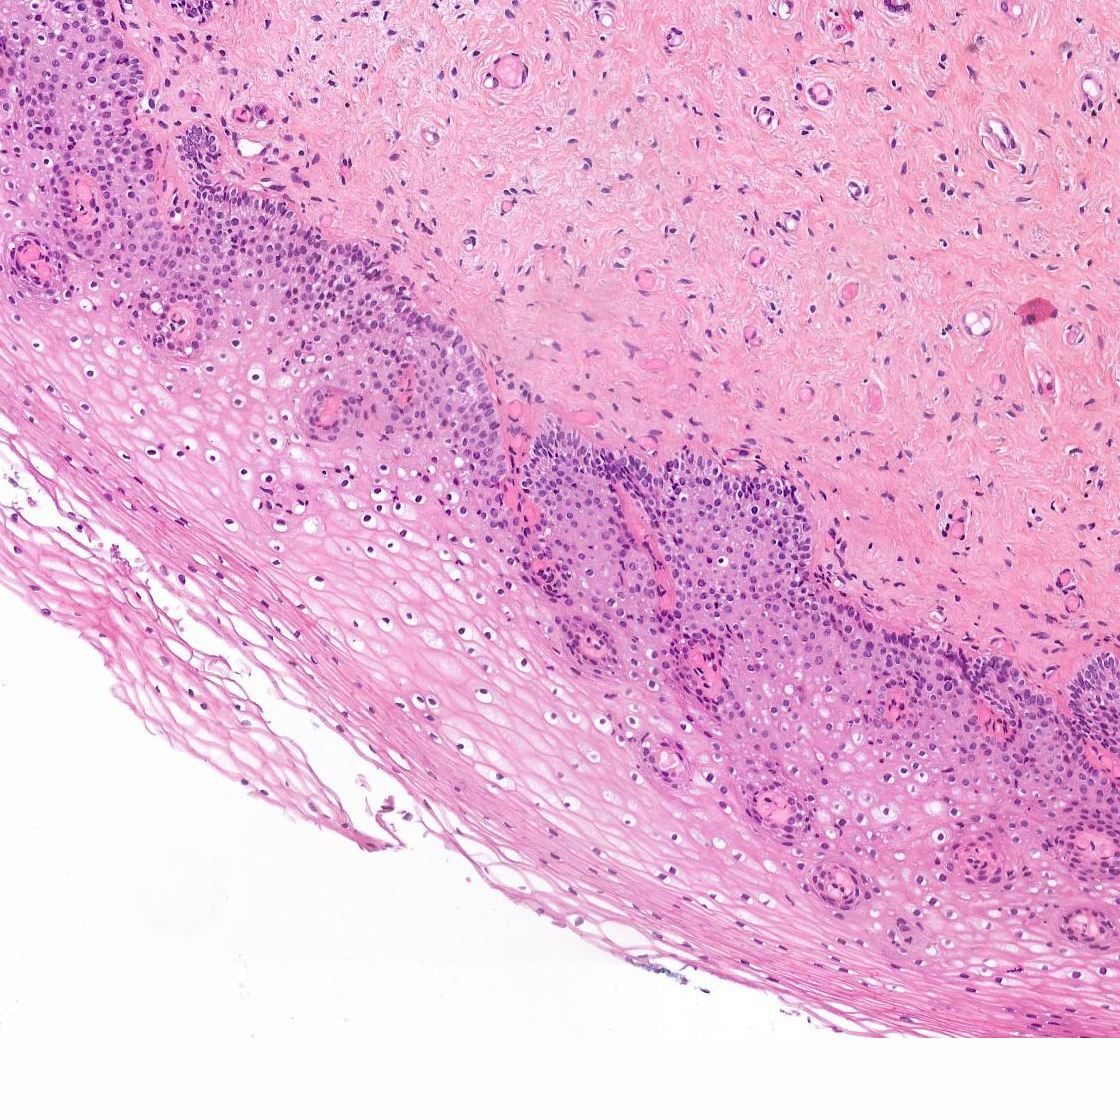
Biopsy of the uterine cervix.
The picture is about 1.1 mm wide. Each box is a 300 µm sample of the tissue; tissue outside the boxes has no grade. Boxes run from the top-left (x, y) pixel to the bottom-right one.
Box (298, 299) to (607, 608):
Benign (normal or subnormal).
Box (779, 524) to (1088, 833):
Benign (normal or subnormal).